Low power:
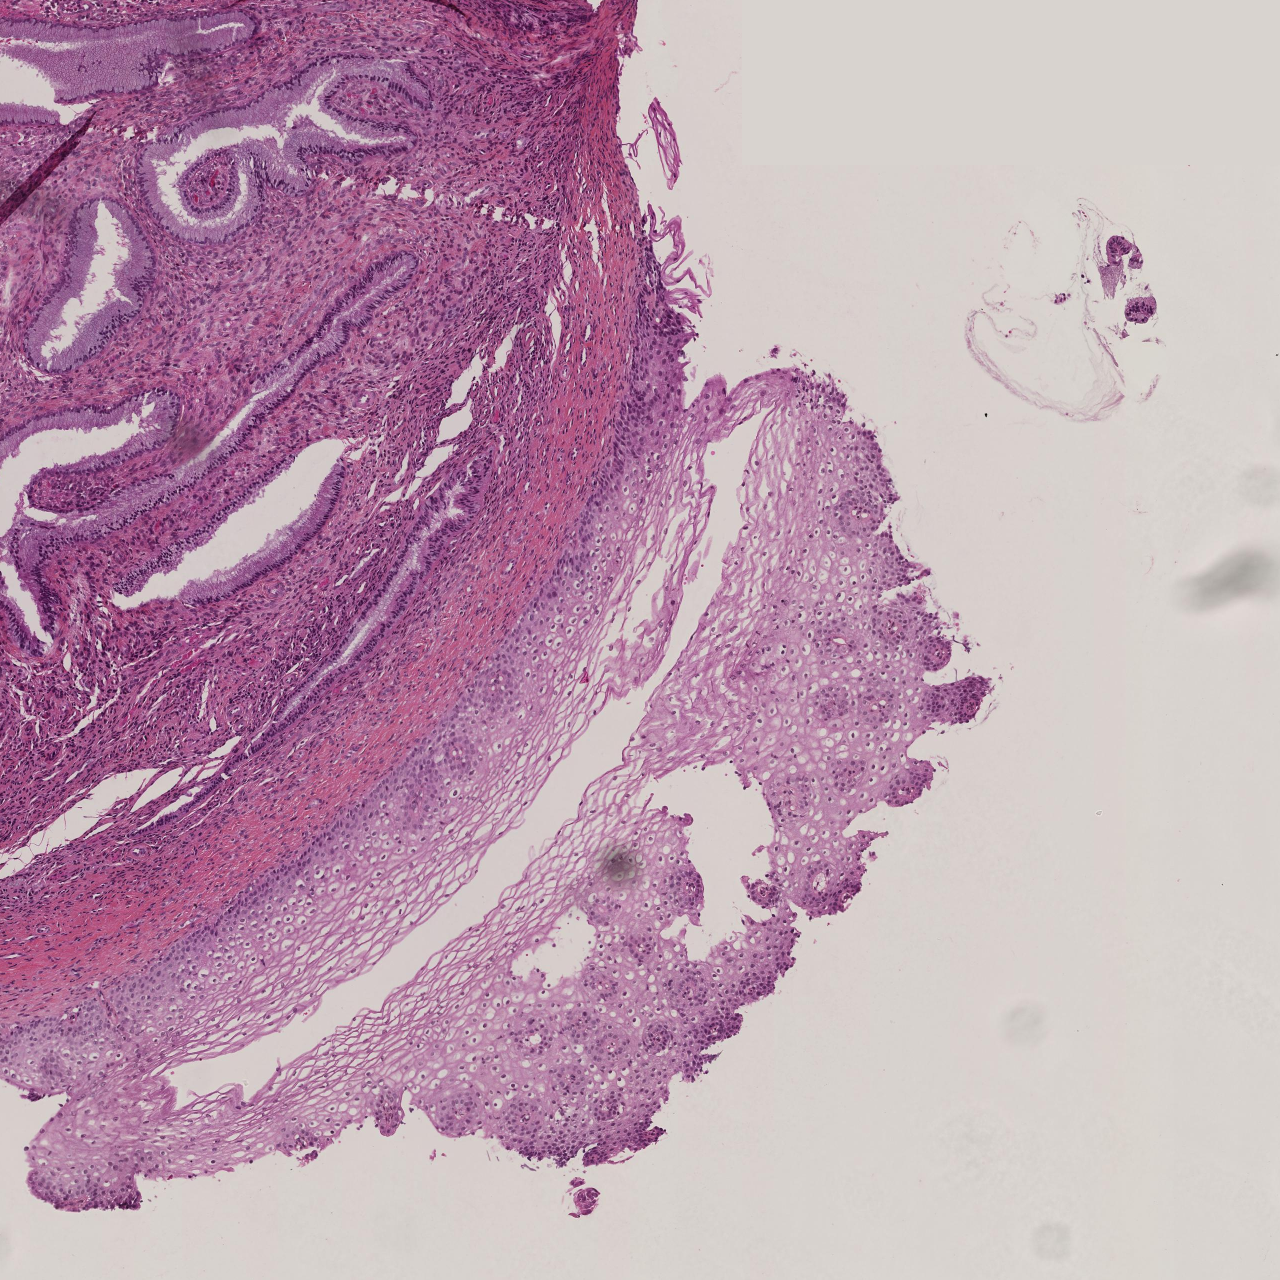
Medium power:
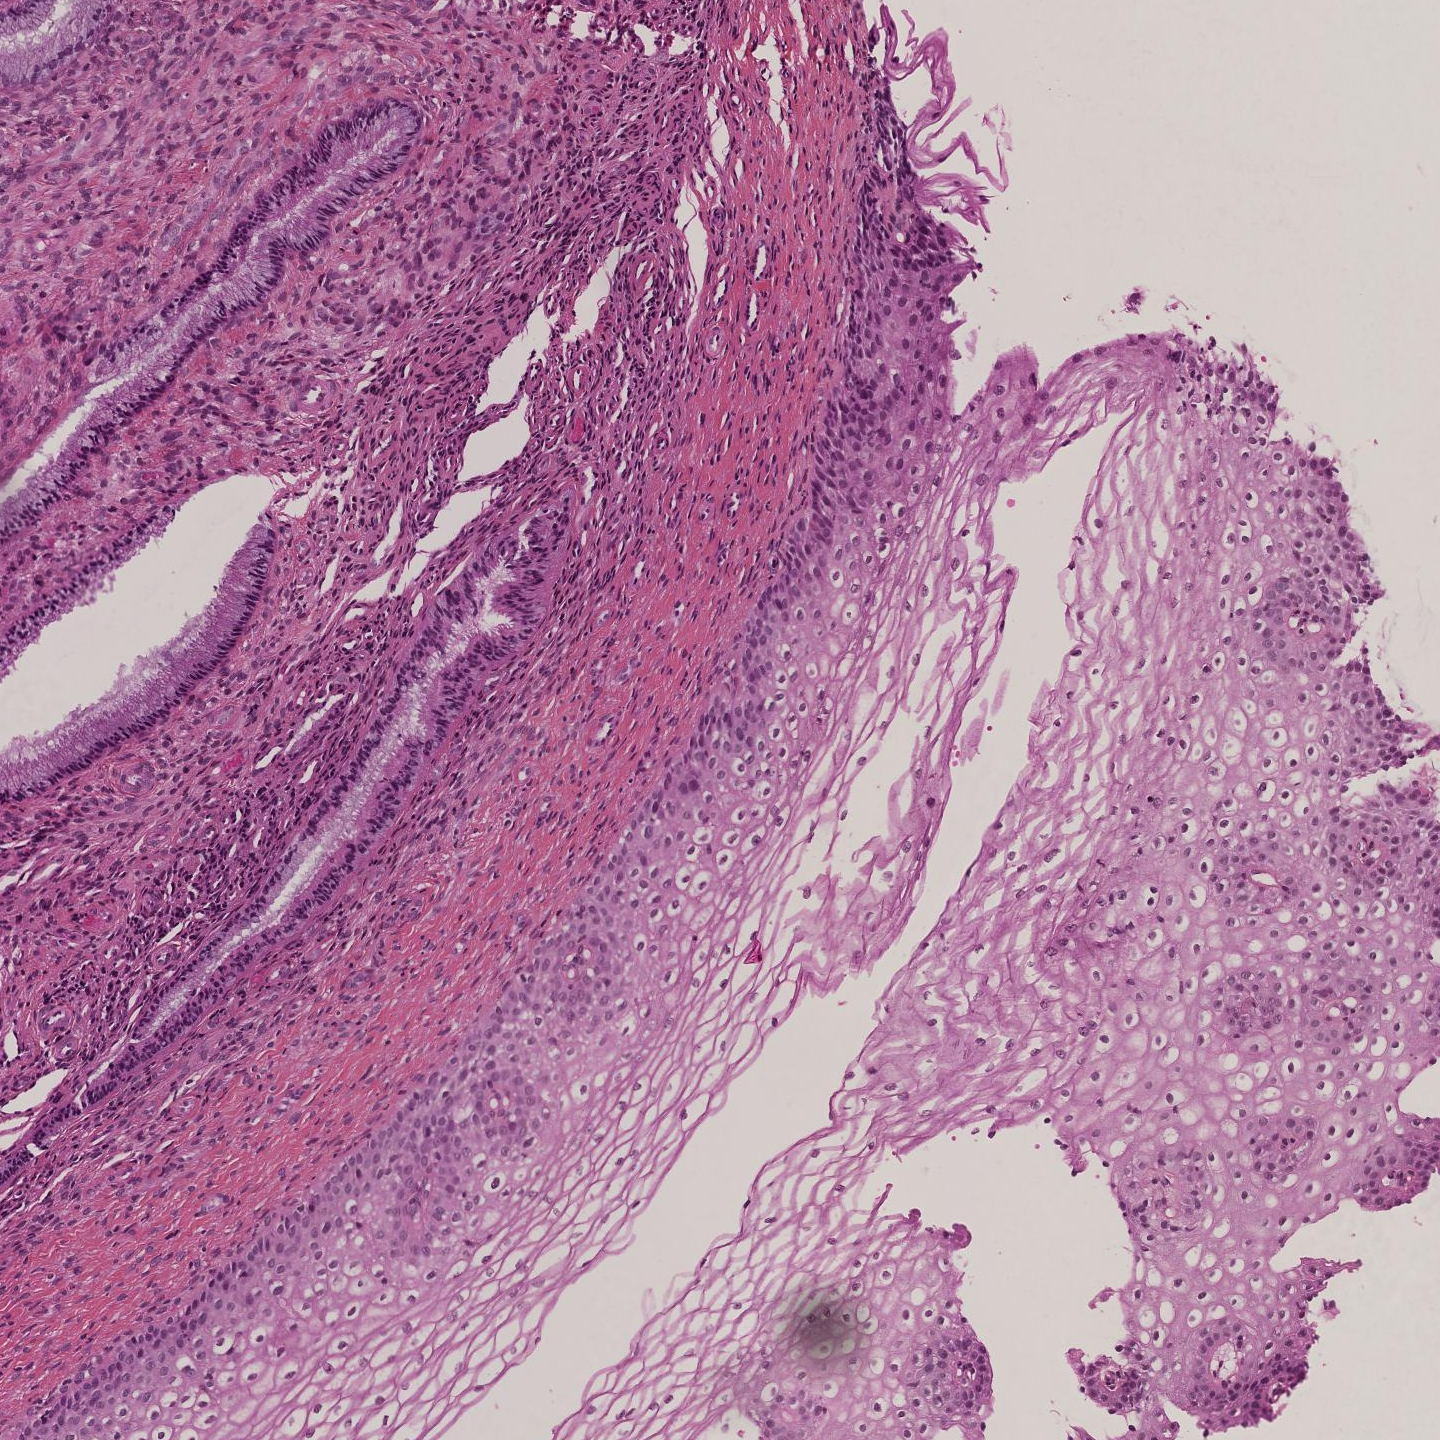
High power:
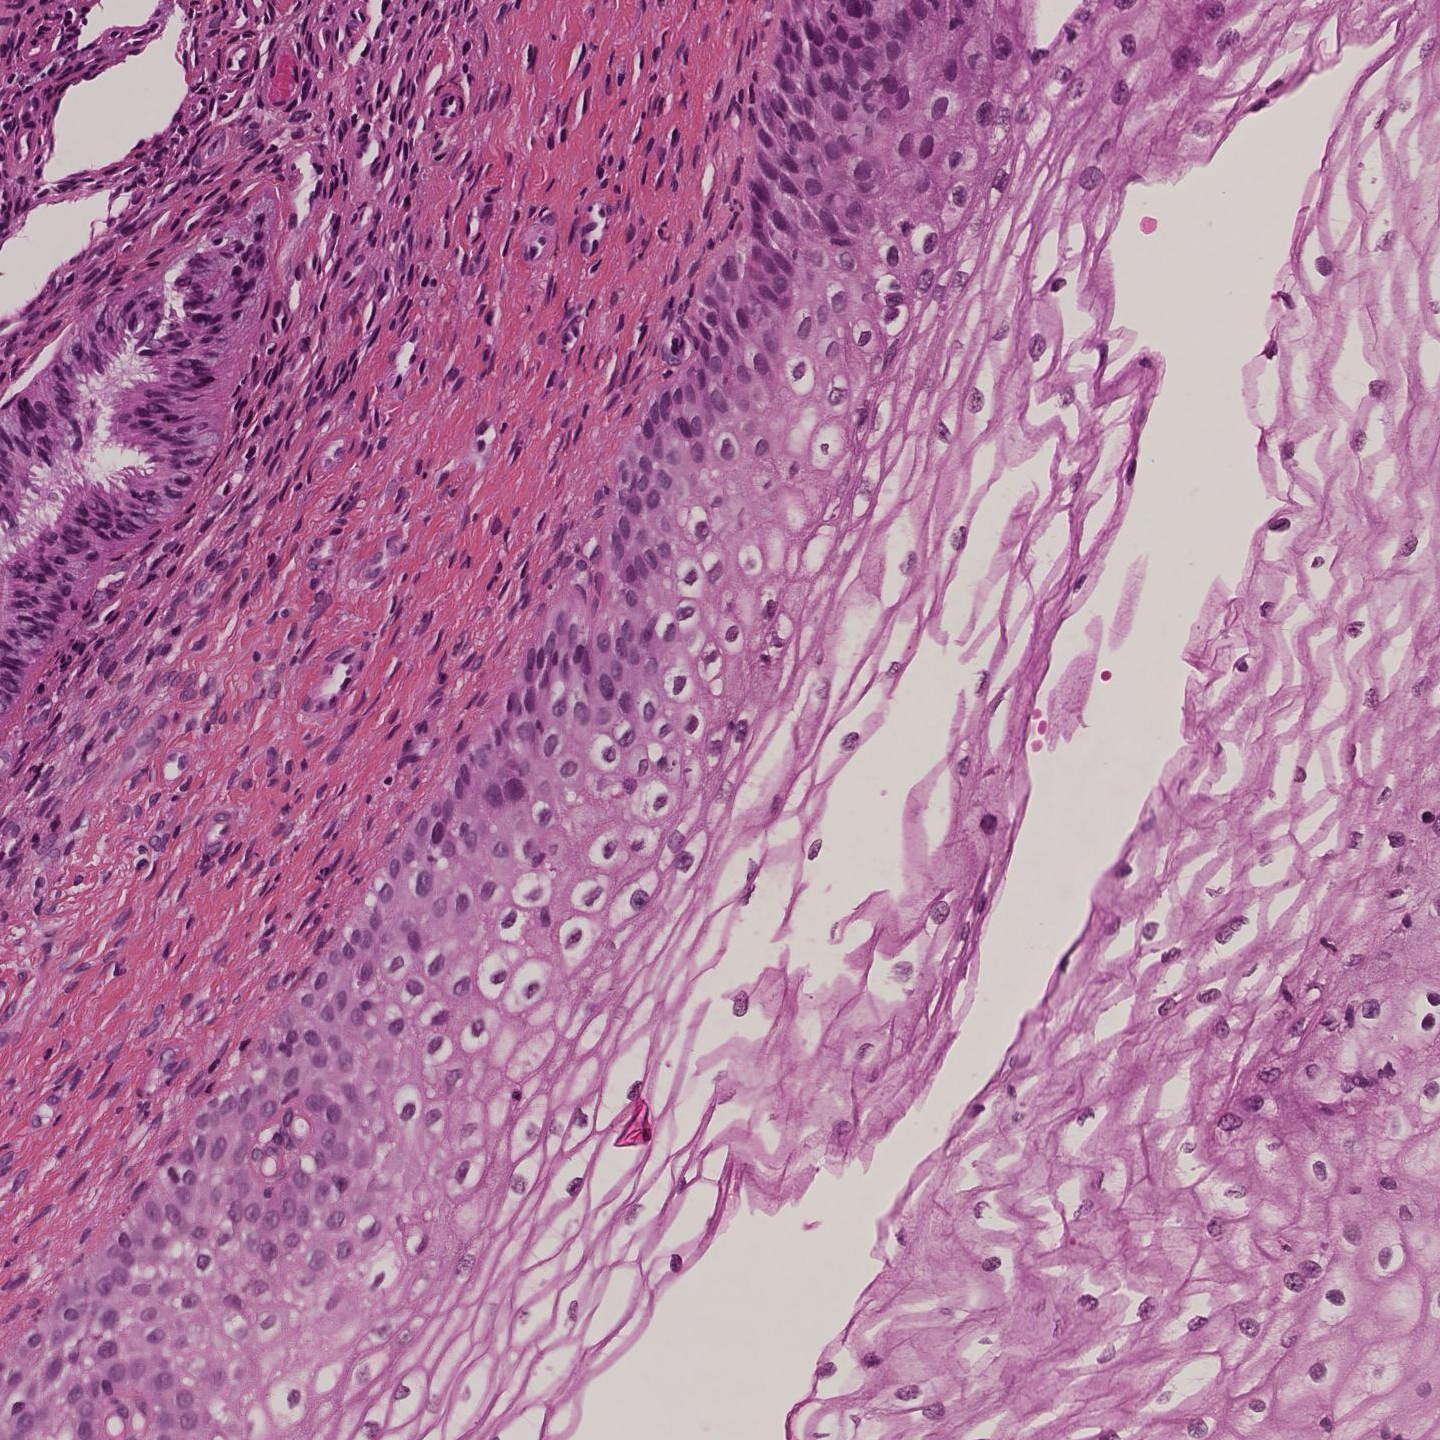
Cervical biopsy.
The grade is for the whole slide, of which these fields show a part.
Slide grade: benign.